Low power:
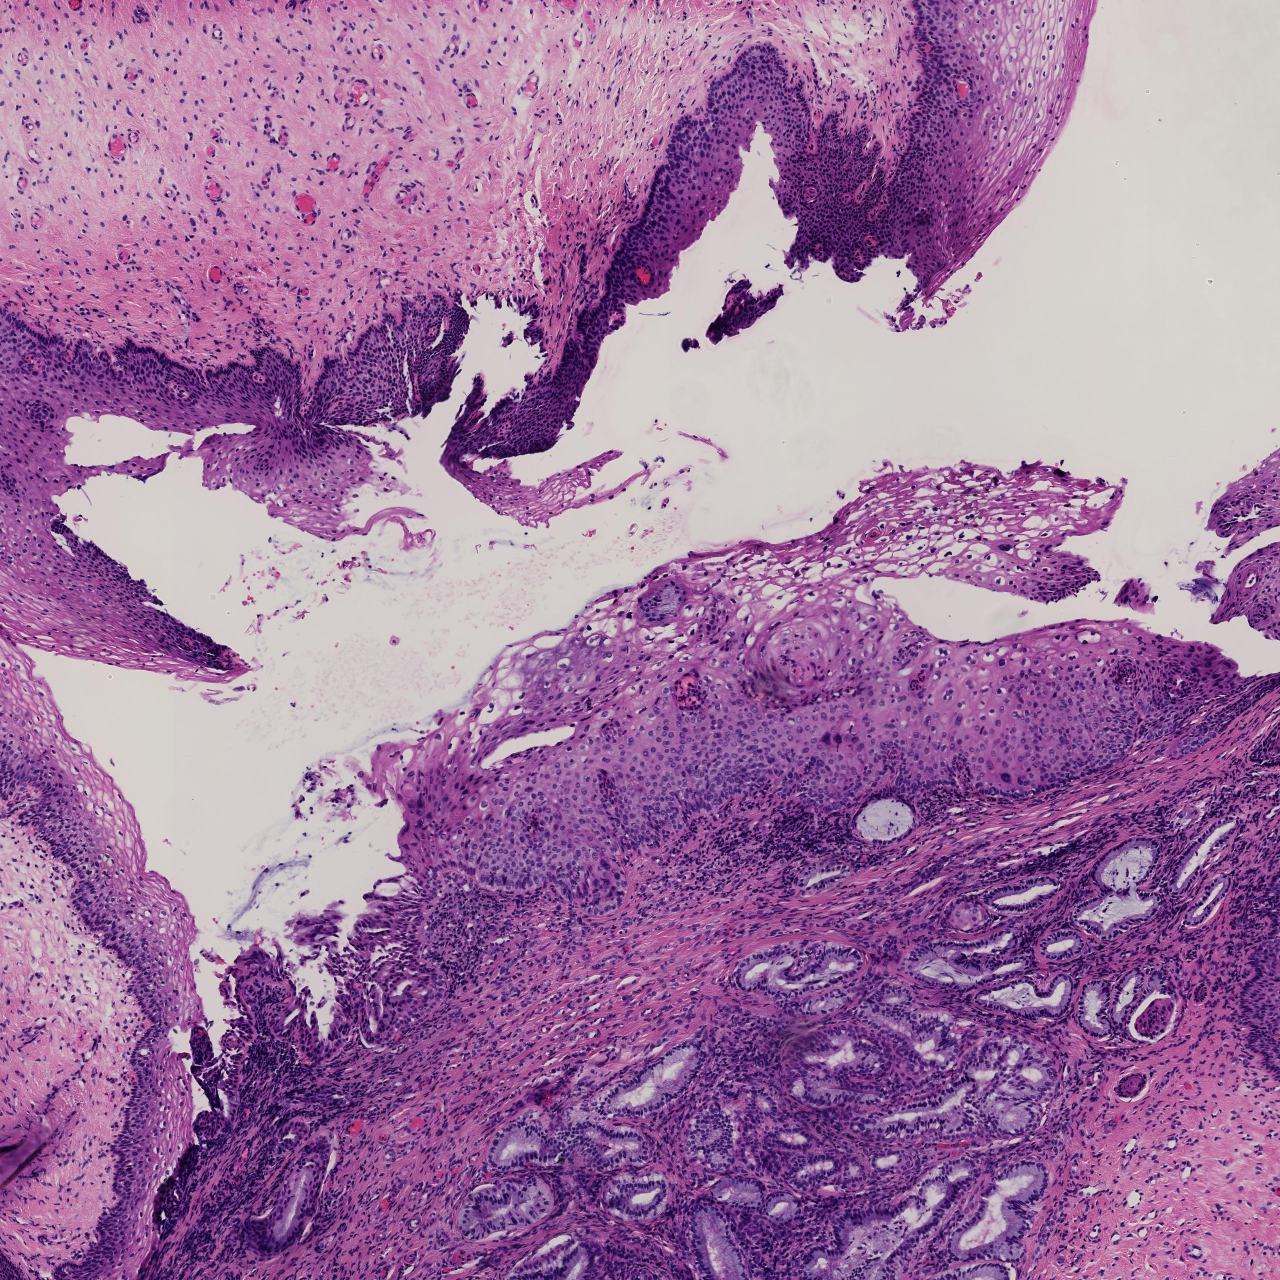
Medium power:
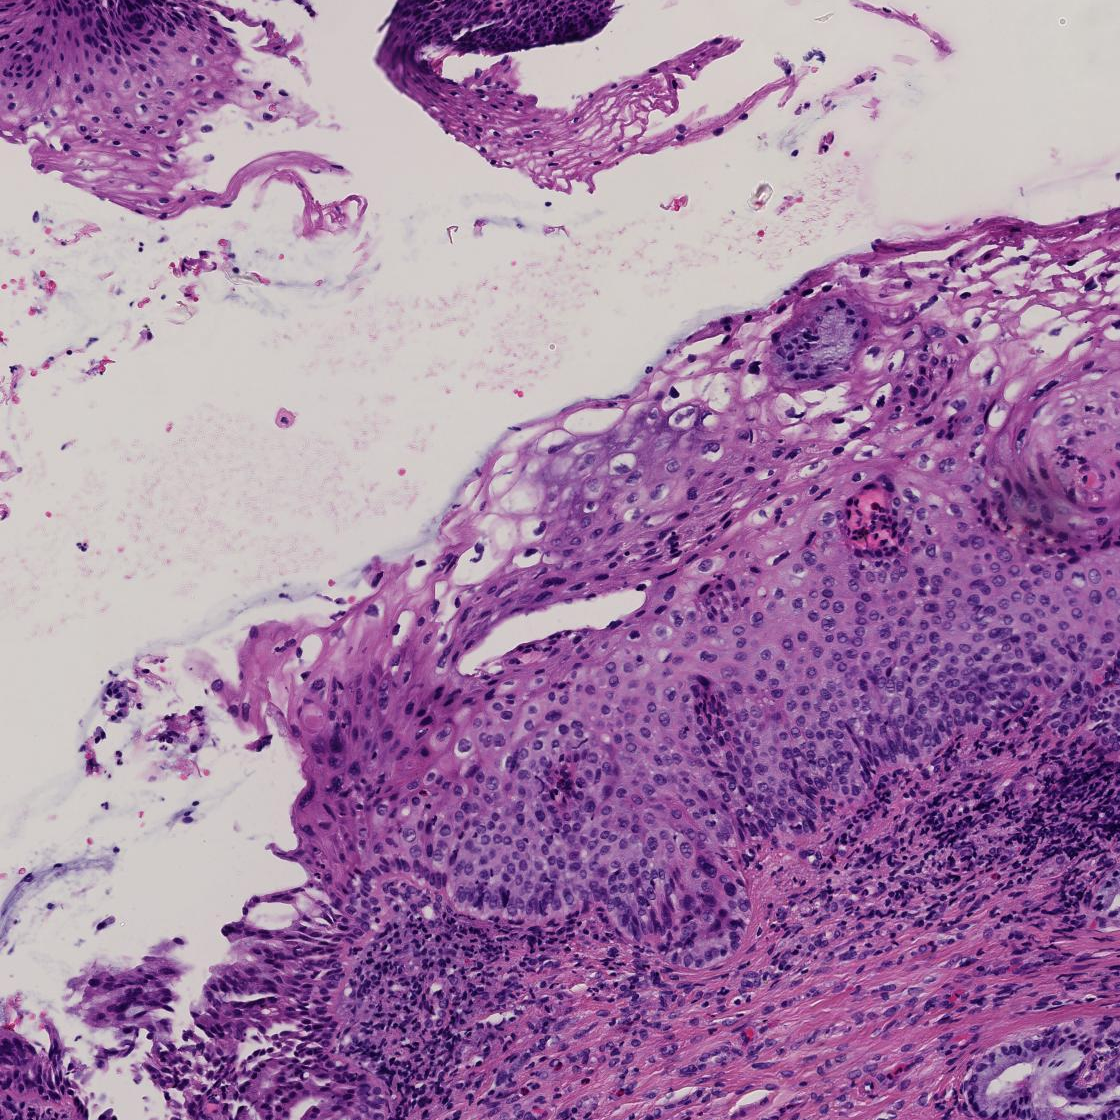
Cervical biopsy.
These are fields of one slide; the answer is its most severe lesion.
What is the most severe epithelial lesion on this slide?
Slide grade: LSIL (low-grade squamous intraepithelial lesion).